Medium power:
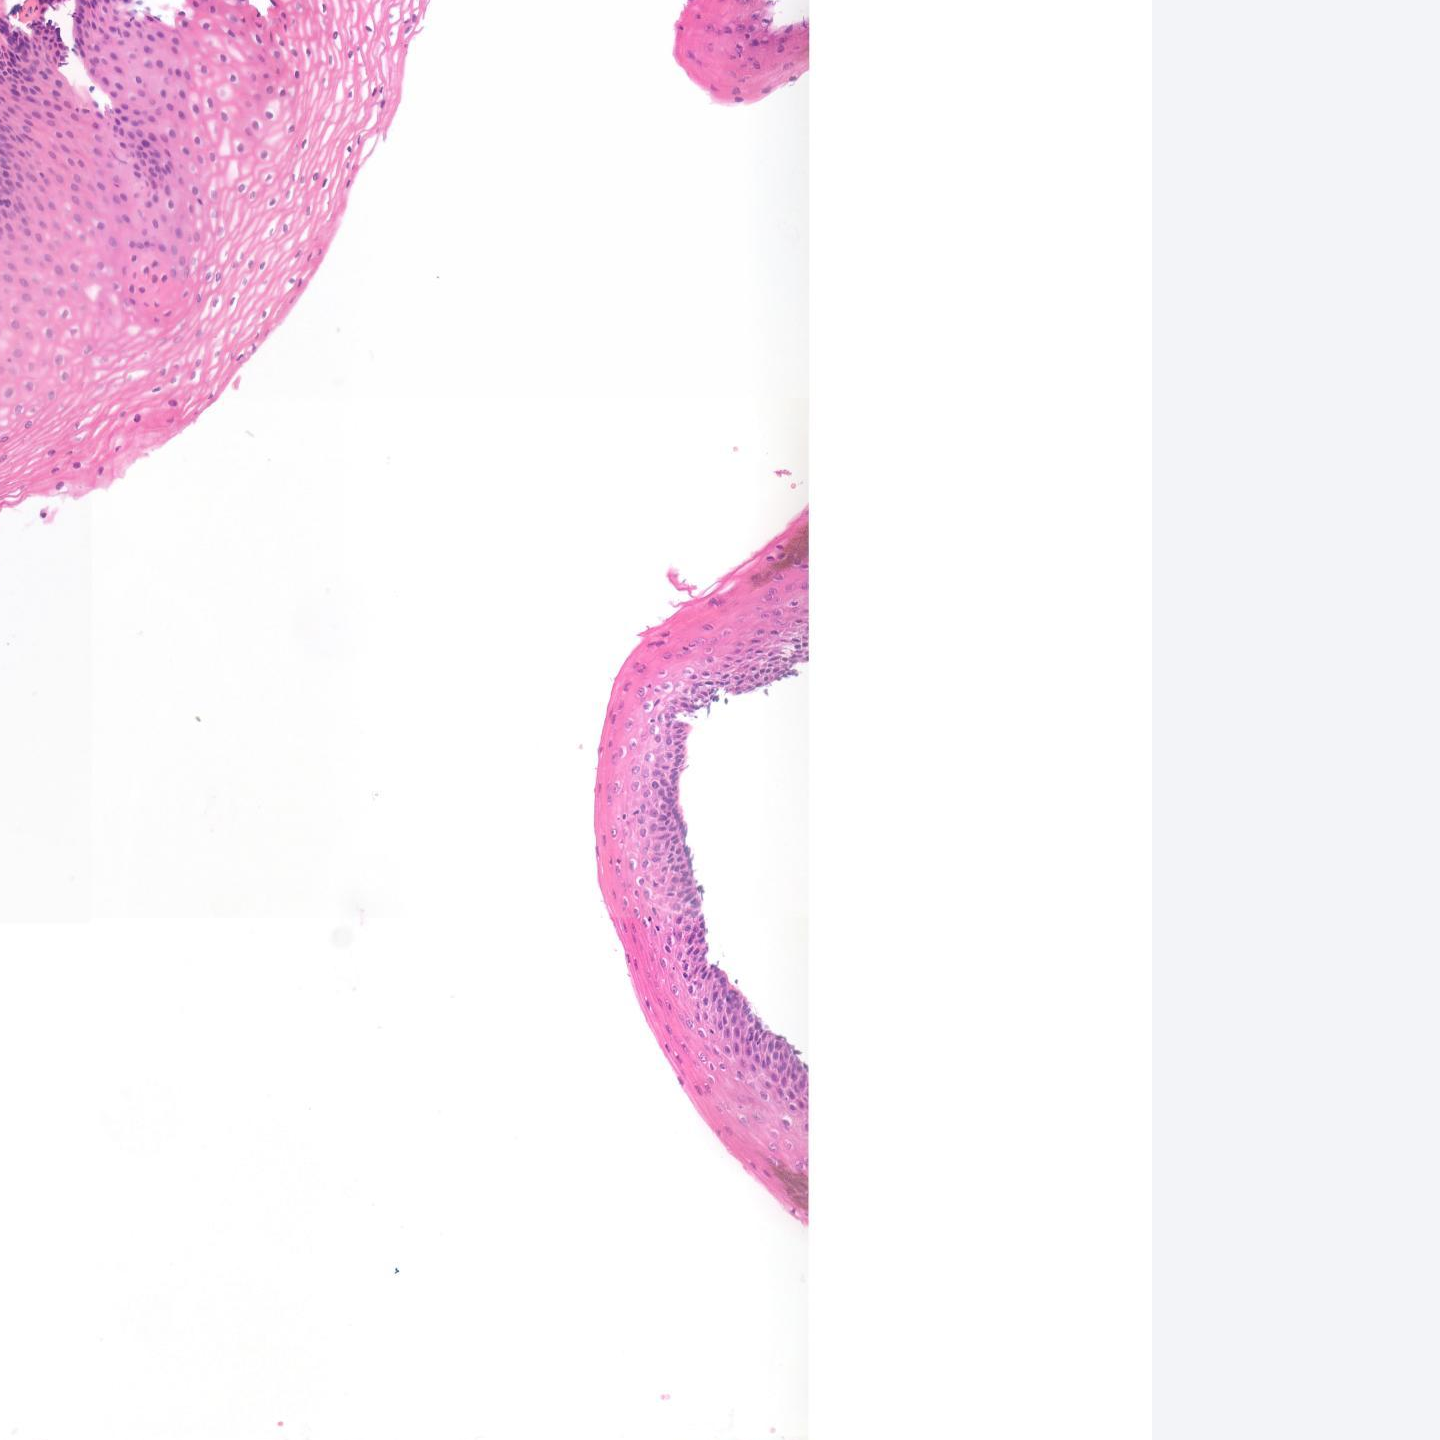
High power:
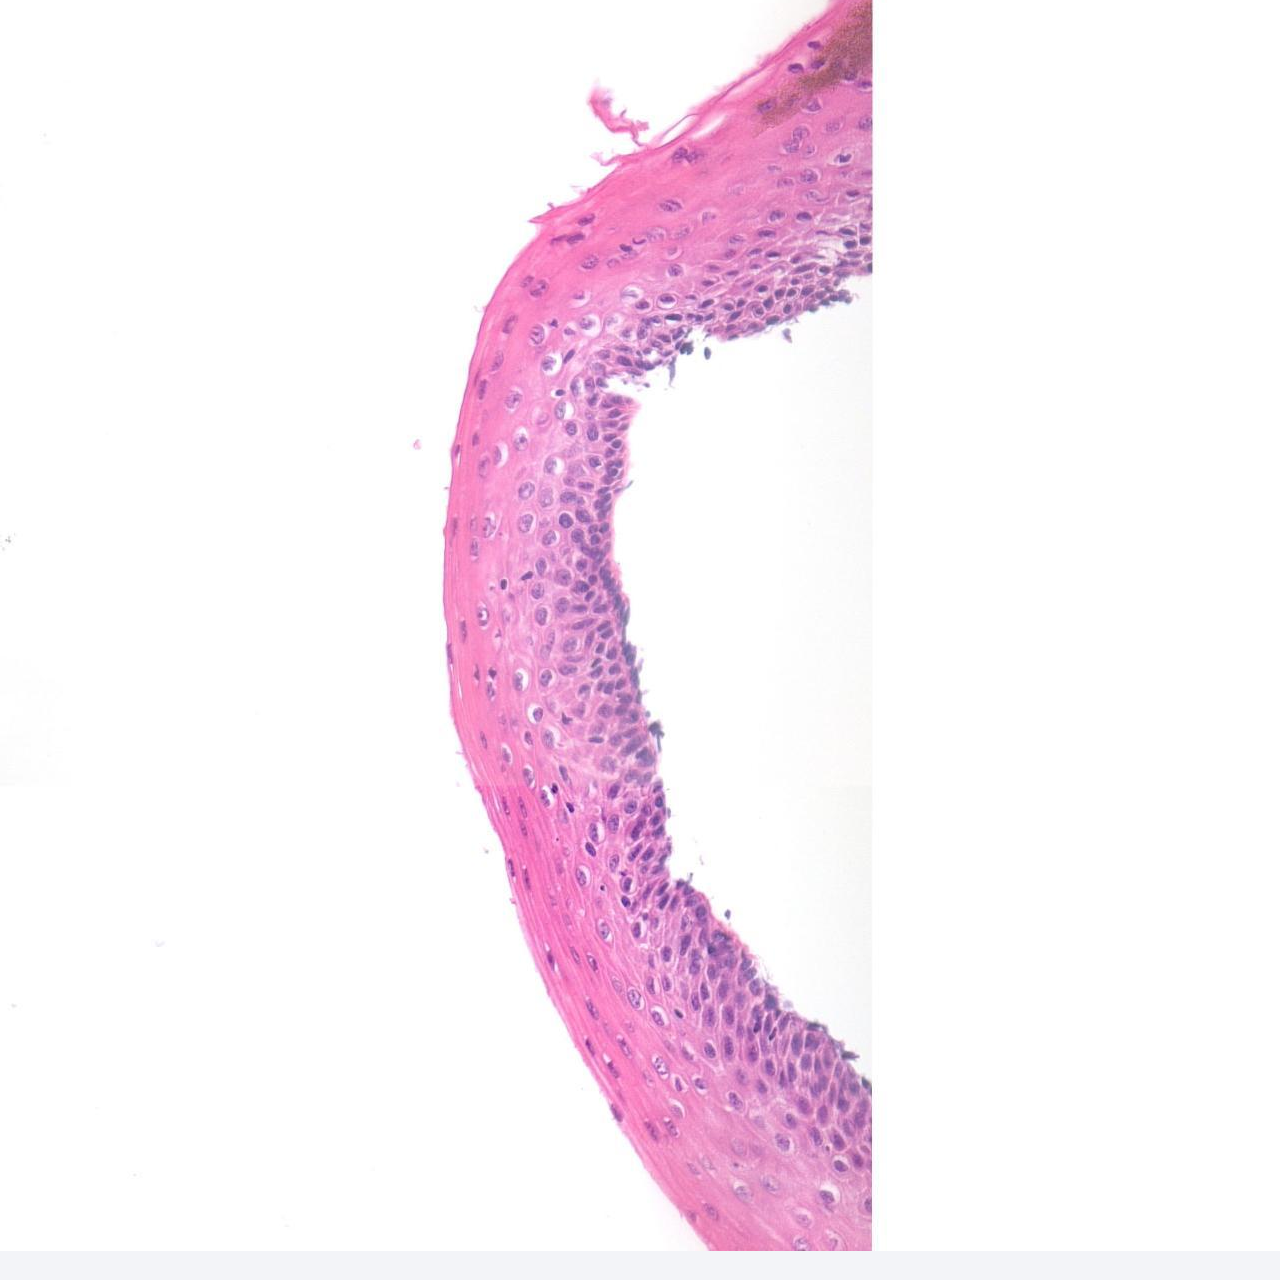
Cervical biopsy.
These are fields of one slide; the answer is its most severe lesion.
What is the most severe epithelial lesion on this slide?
Slide grade: LSIL (low-grade squamous intraepithelial lesion).